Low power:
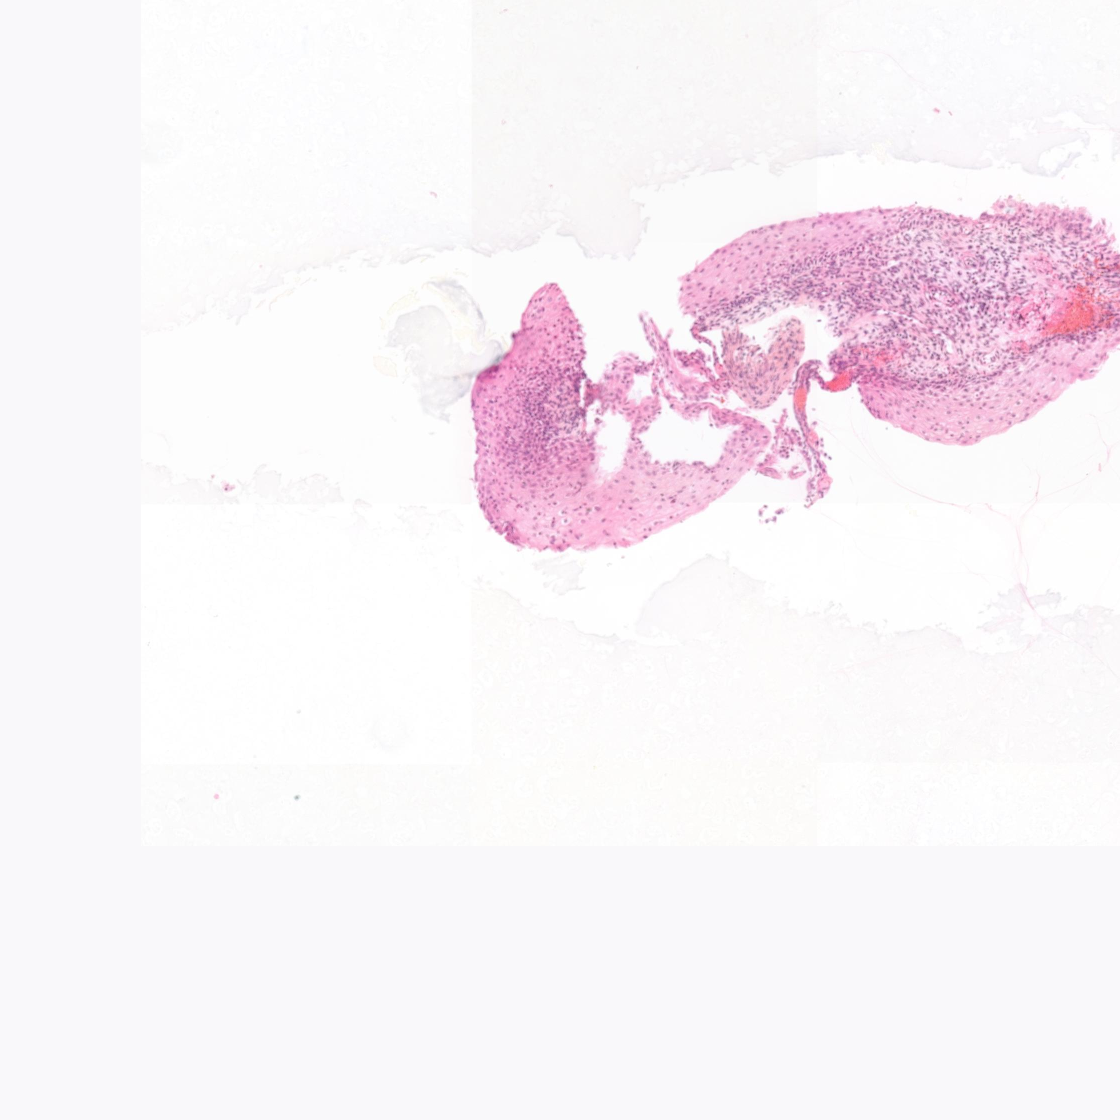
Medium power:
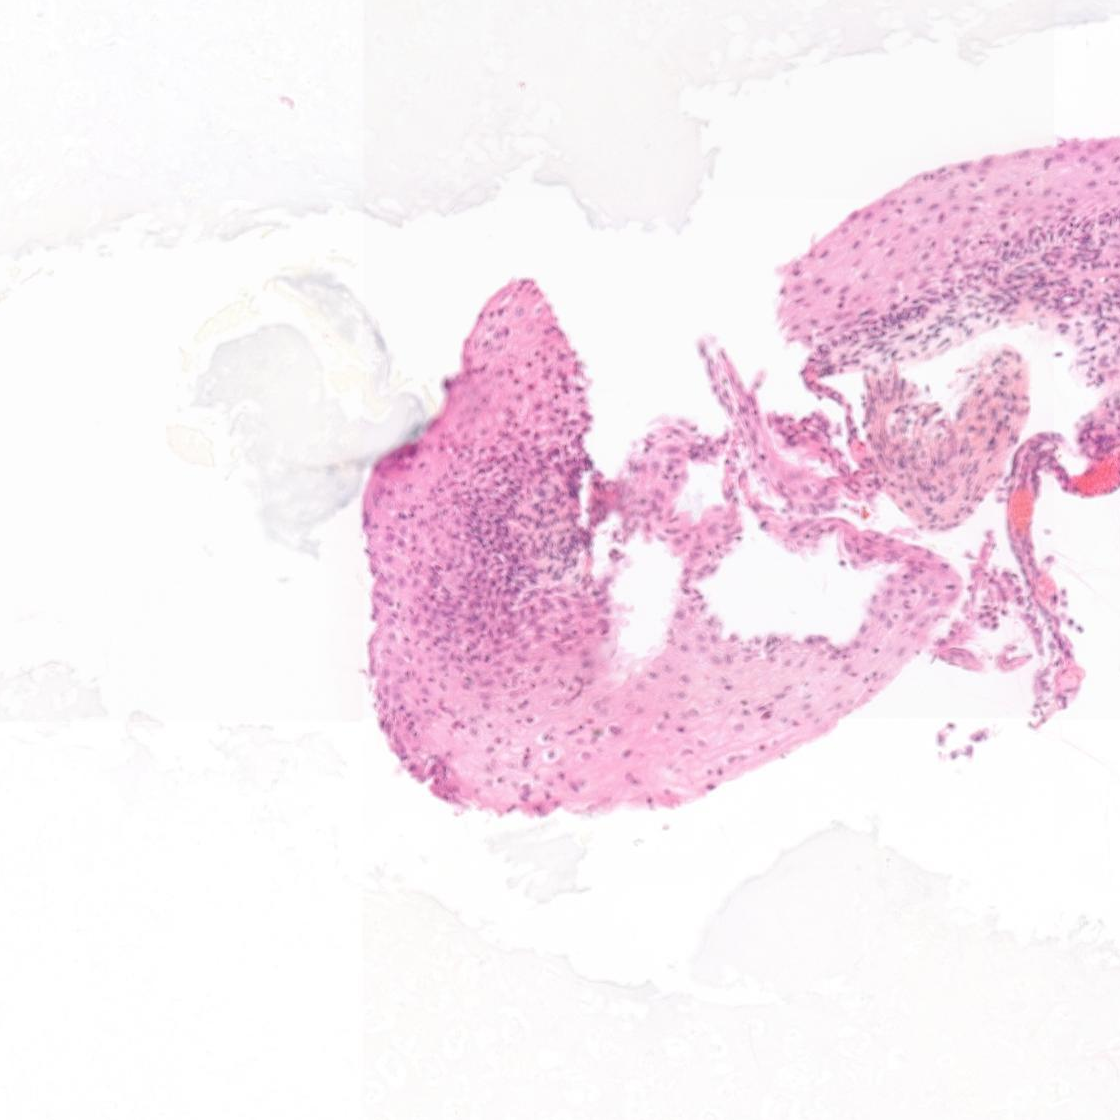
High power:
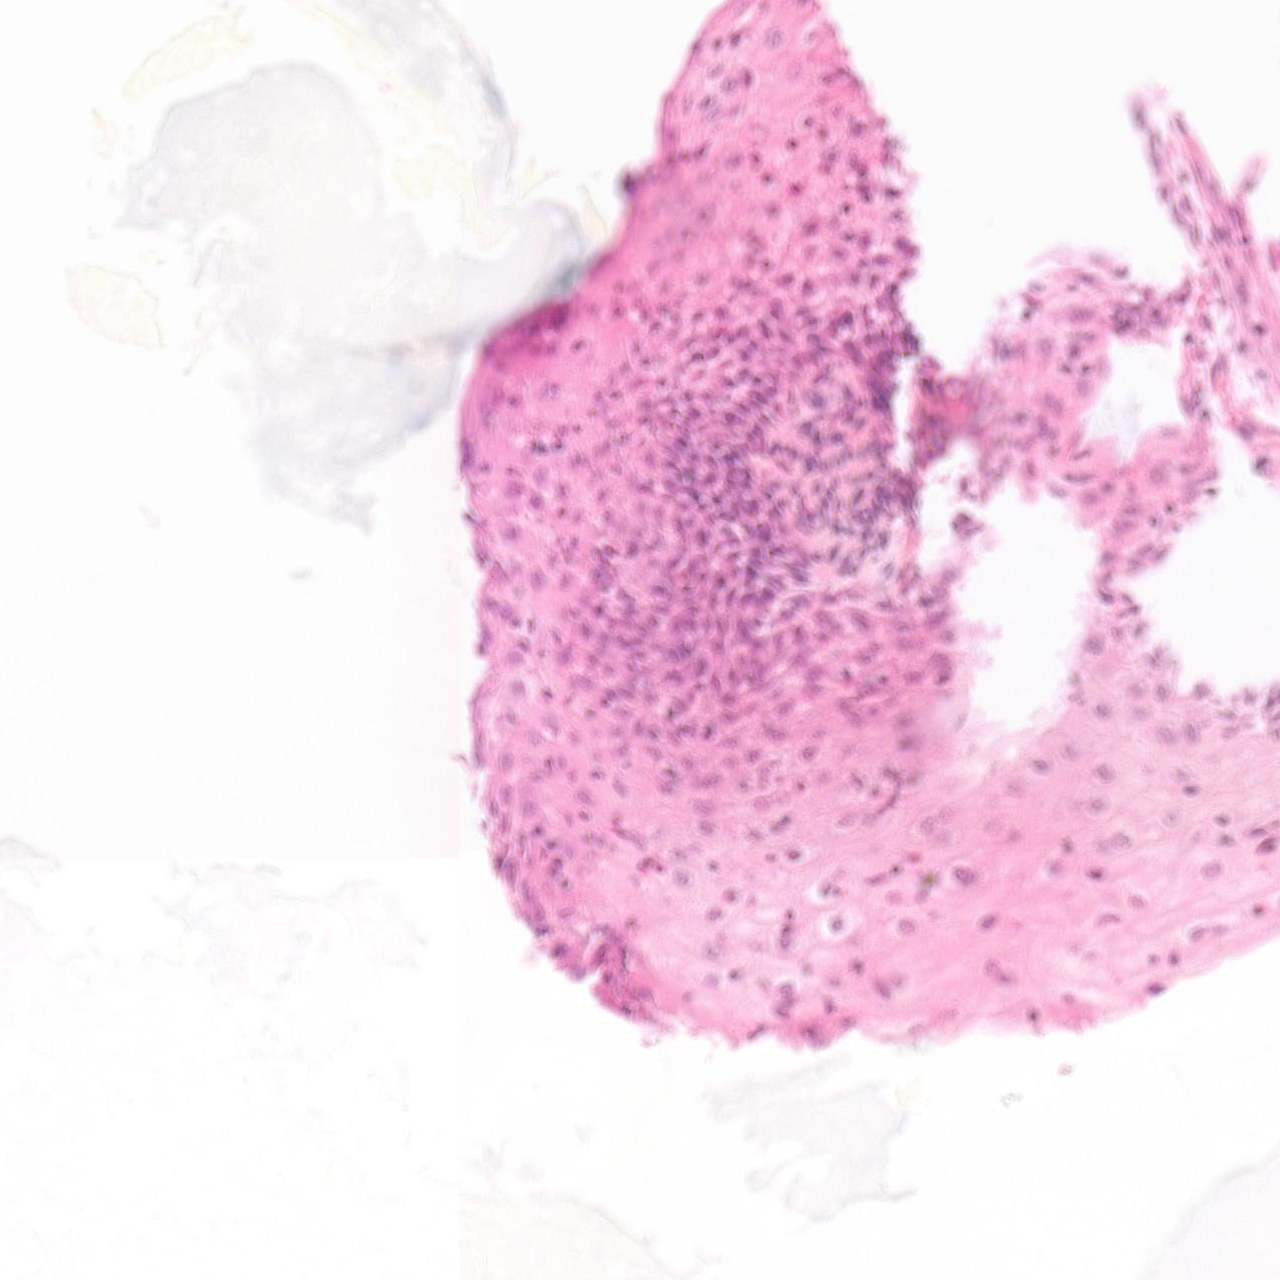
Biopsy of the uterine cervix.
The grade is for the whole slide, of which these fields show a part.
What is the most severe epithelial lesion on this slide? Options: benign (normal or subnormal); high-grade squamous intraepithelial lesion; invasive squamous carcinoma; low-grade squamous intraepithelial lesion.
Benign (normal or subnormal).